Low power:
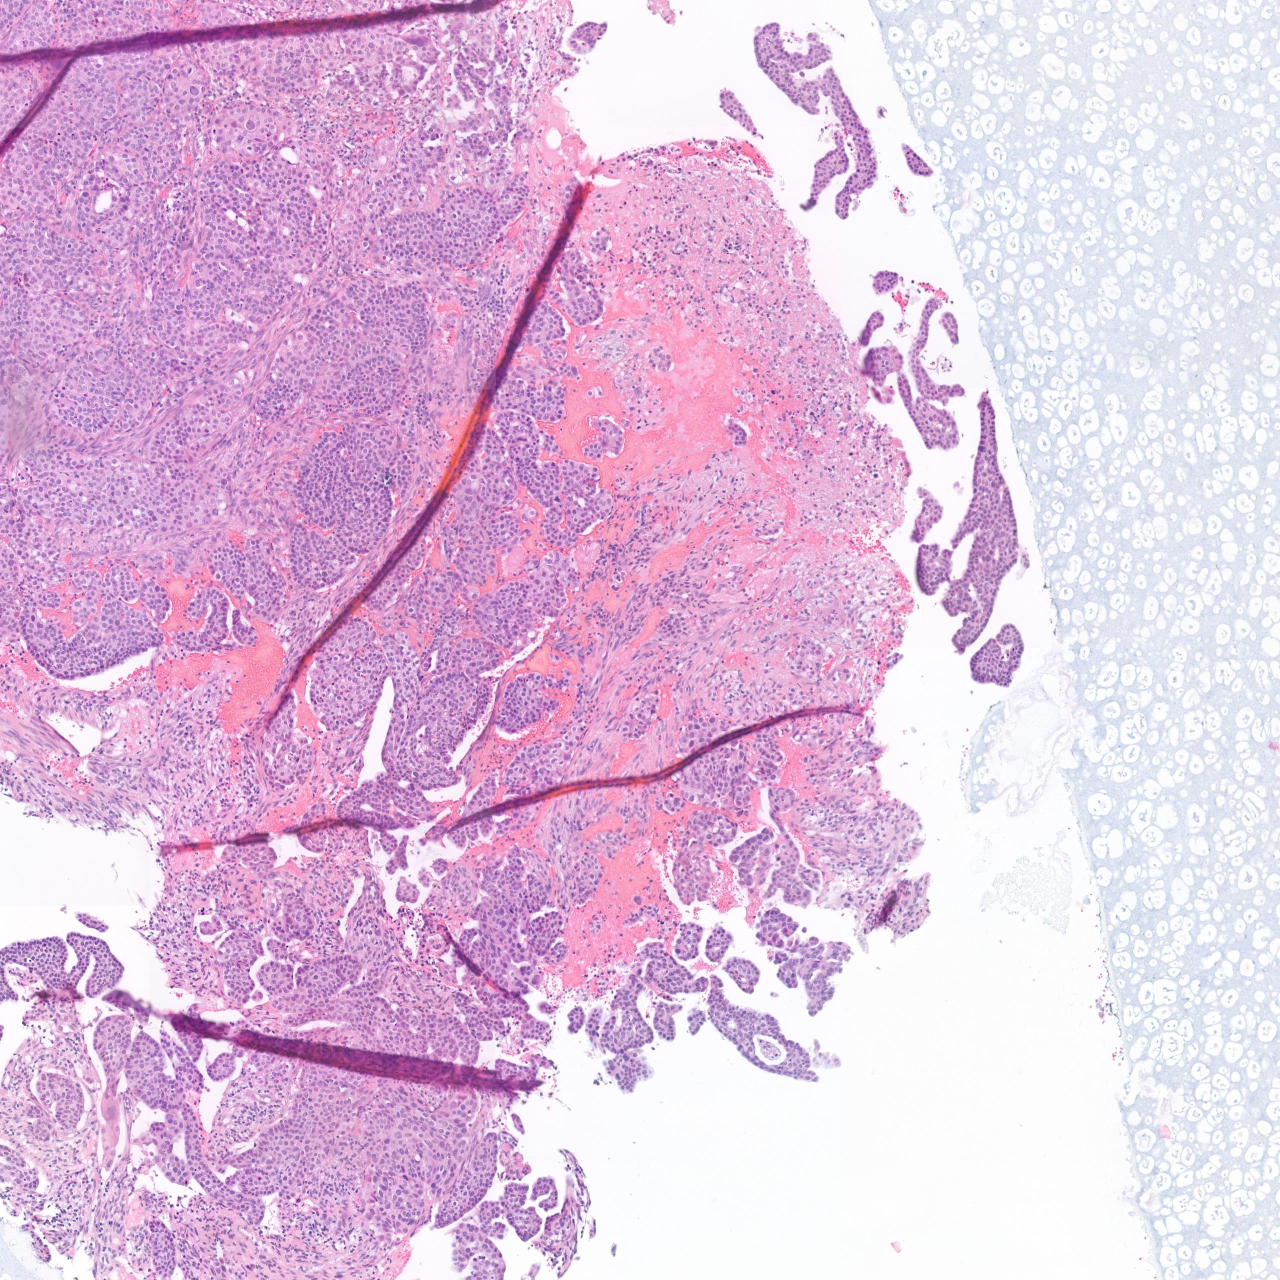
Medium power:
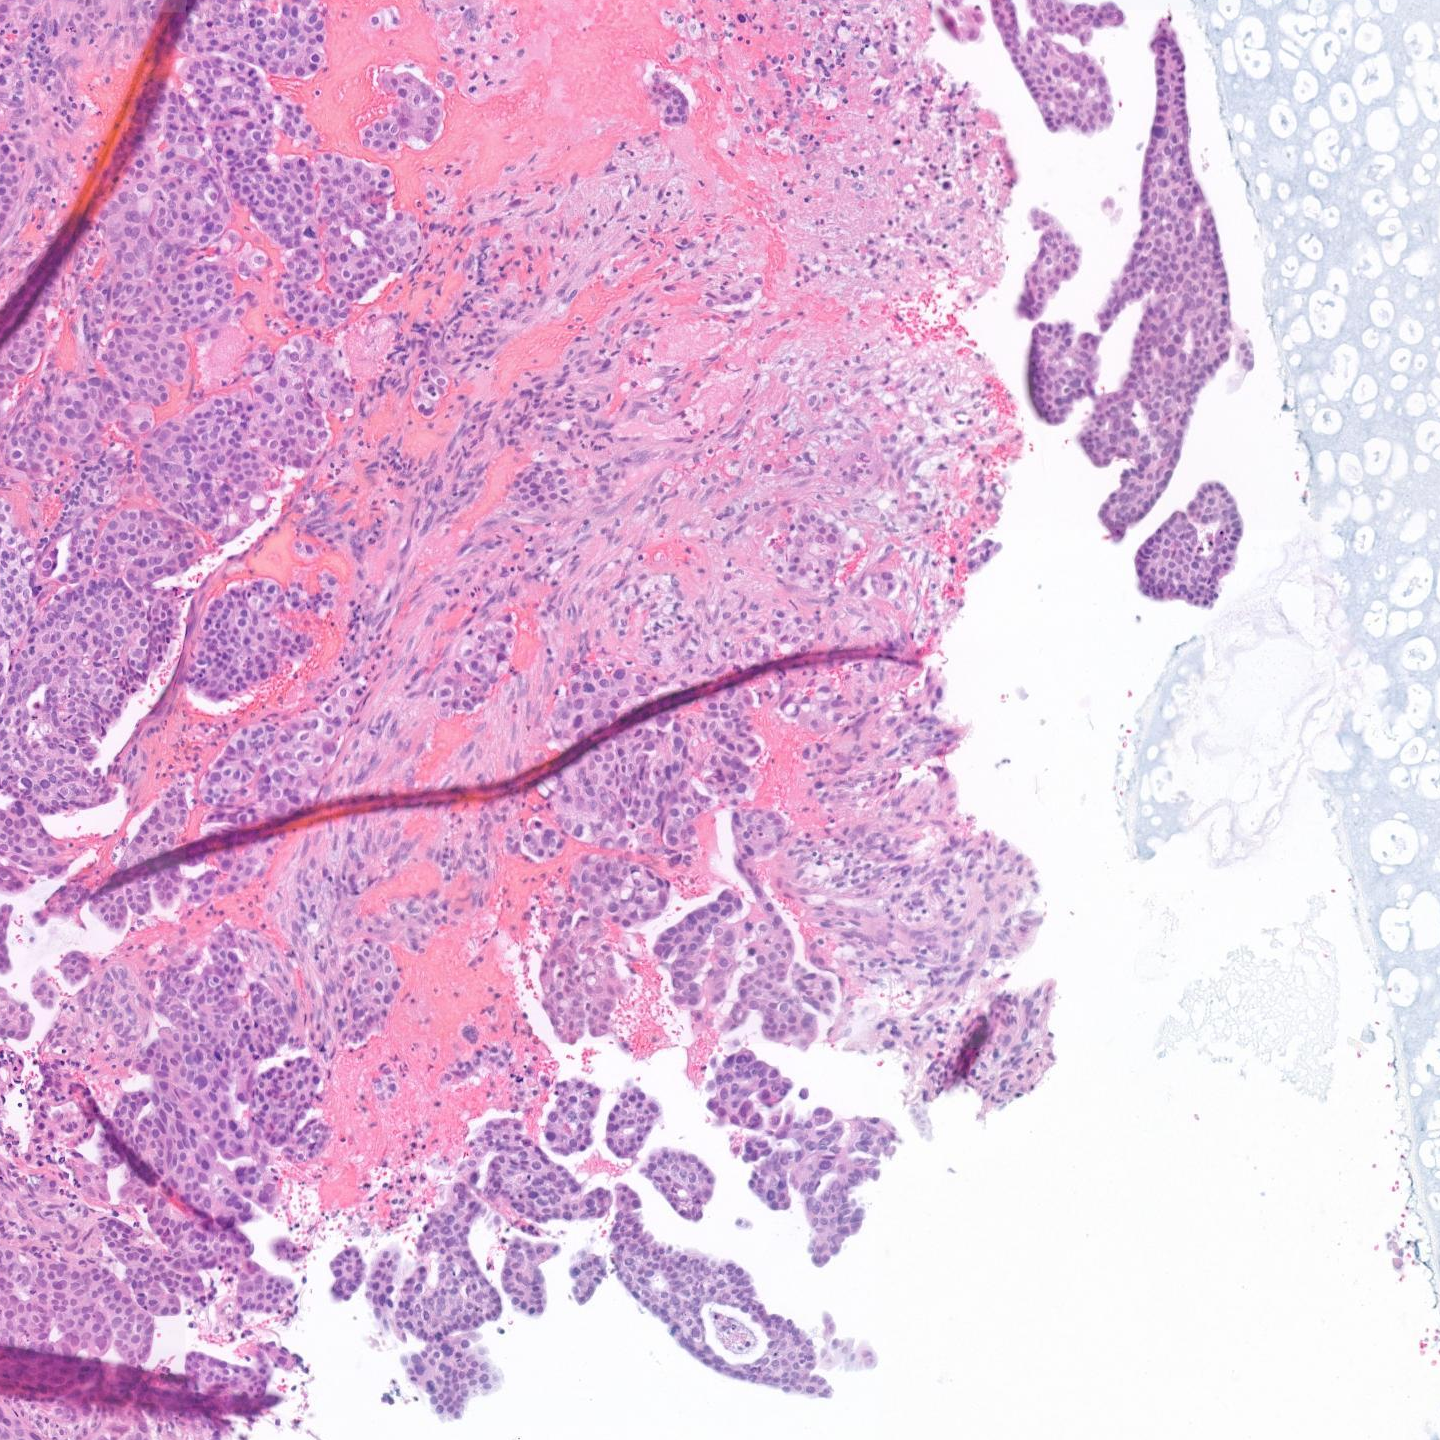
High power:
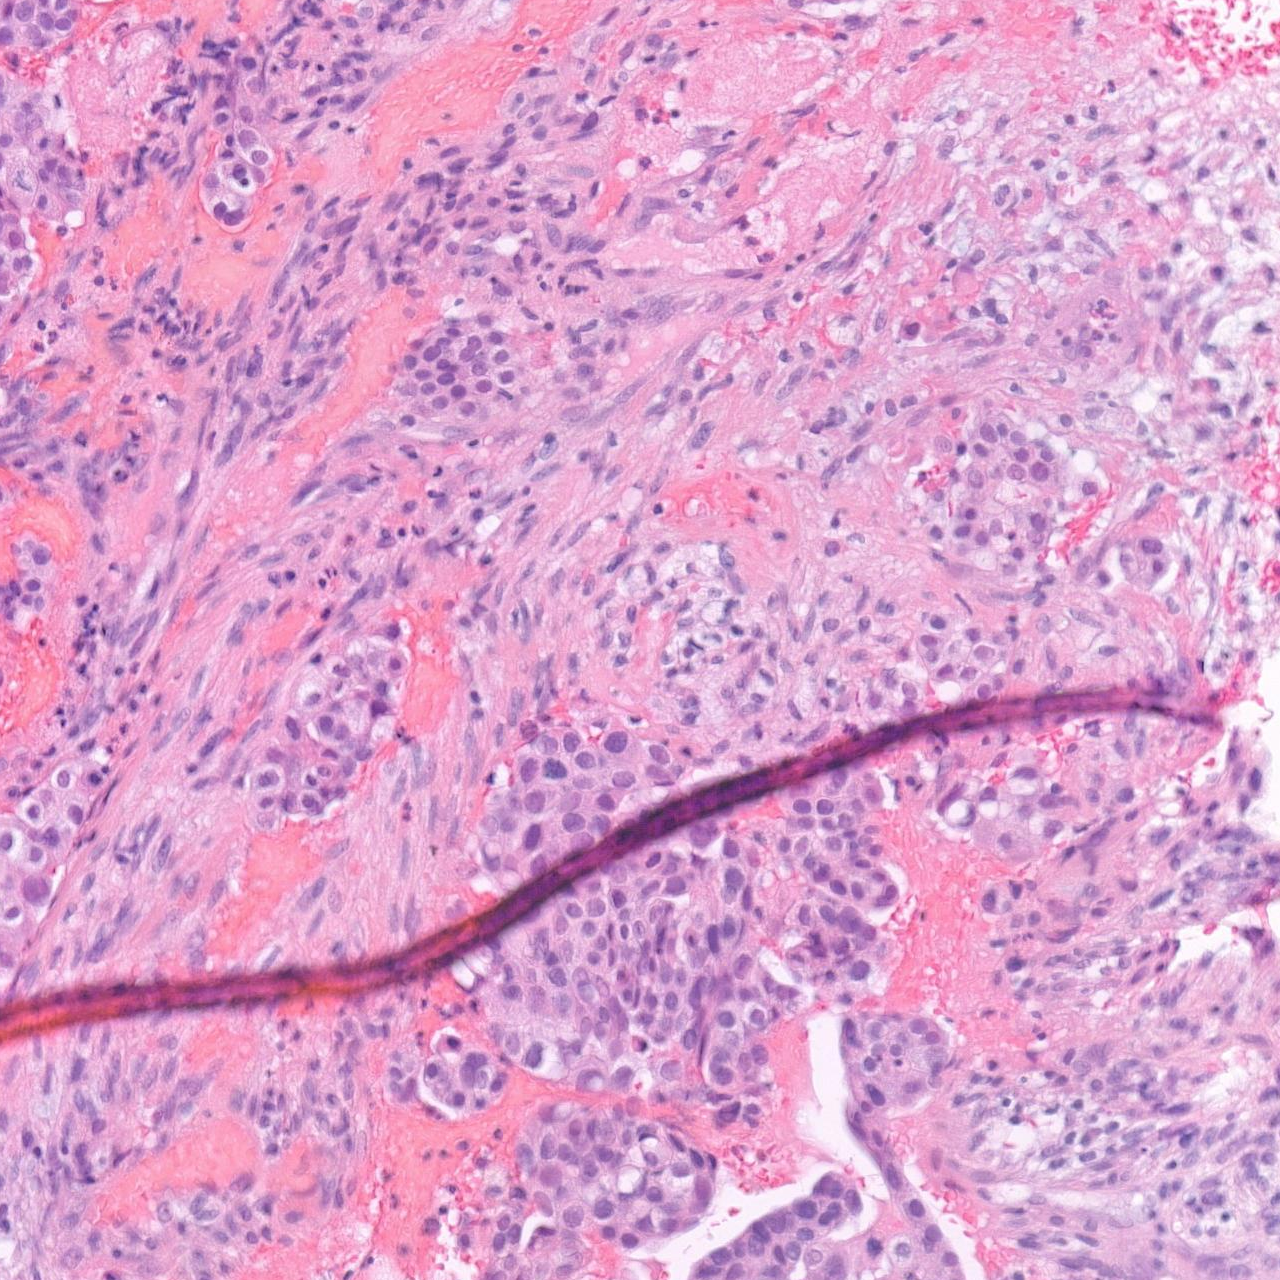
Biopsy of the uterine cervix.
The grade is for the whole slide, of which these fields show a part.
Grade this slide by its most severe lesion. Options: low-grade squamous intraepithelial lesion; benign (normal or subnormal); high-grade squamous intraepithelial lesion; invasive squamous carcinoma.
Invasive squamous carcinoma.